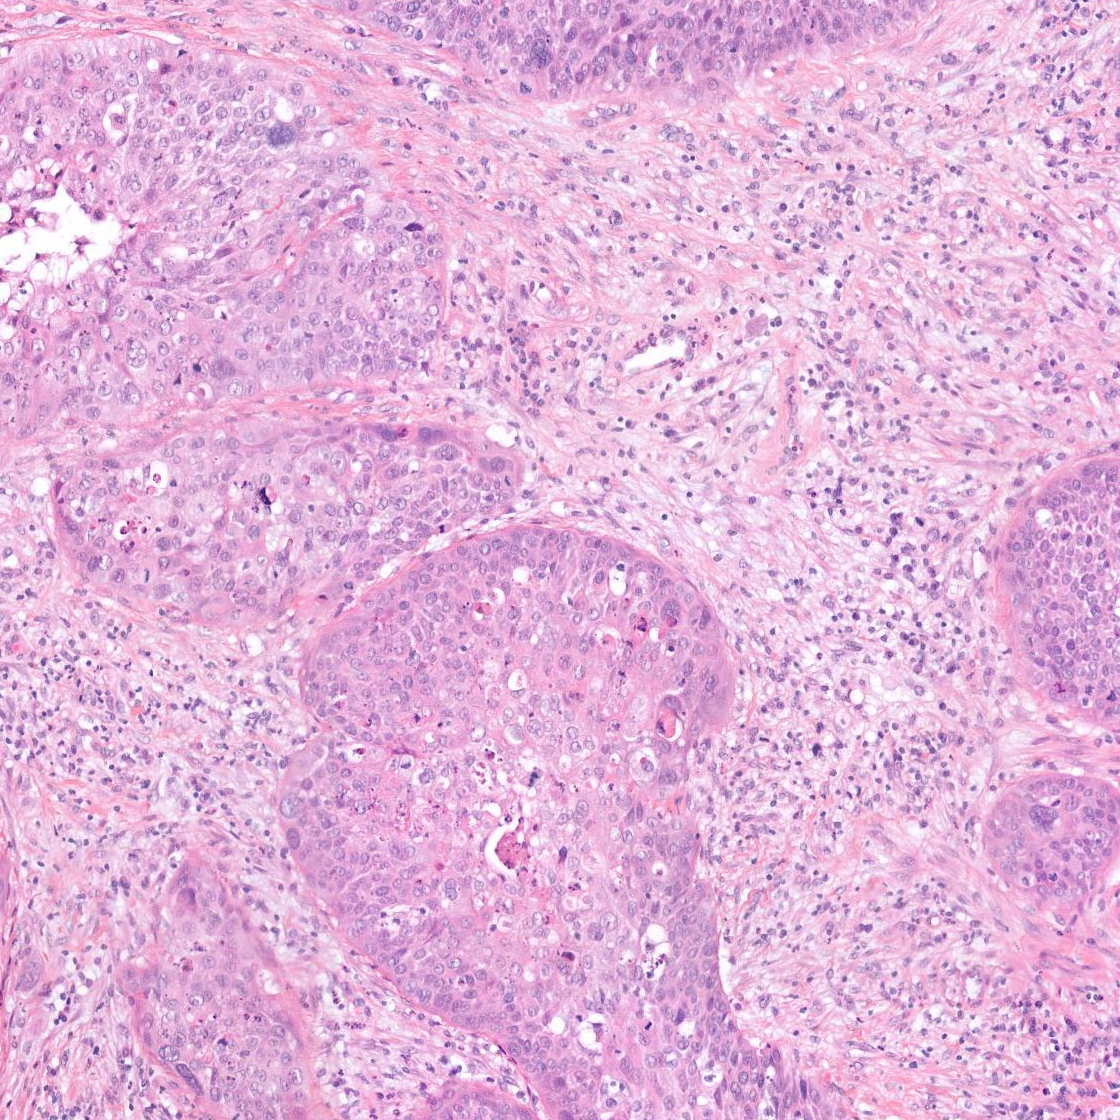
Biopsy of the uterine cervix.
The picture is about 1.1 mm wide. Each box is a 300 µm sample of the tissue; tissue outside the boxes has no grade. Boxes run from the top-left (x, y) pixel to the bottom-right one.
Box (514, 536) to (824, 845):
Invasive cancer (squamous carcinoma).